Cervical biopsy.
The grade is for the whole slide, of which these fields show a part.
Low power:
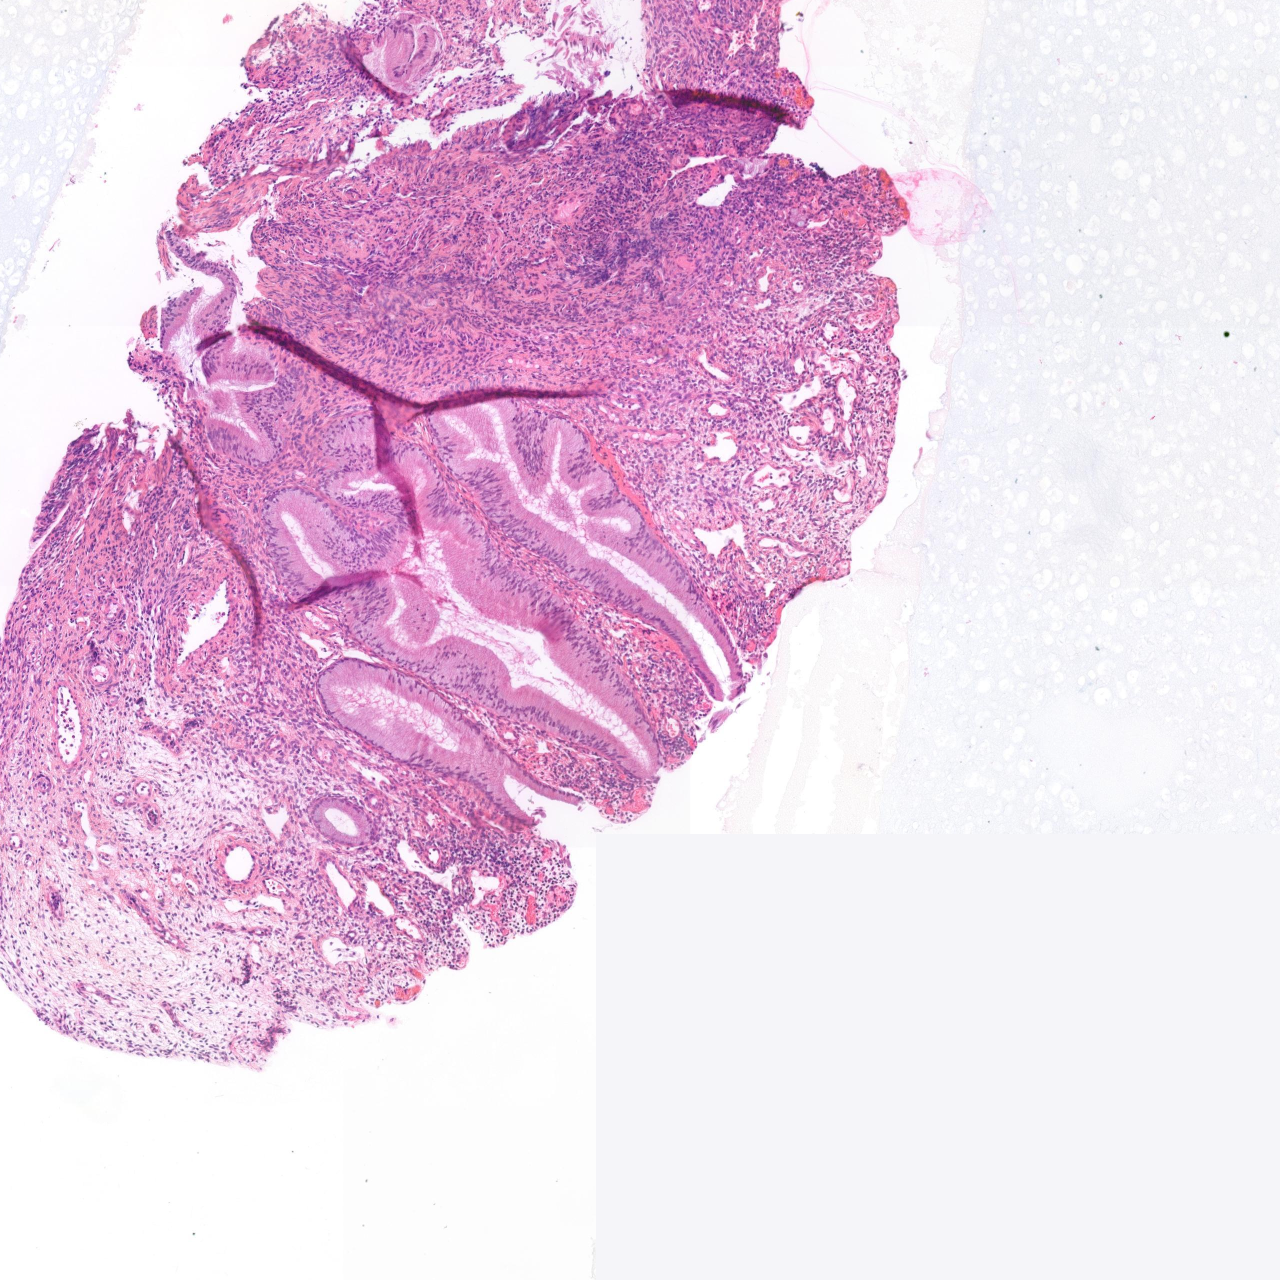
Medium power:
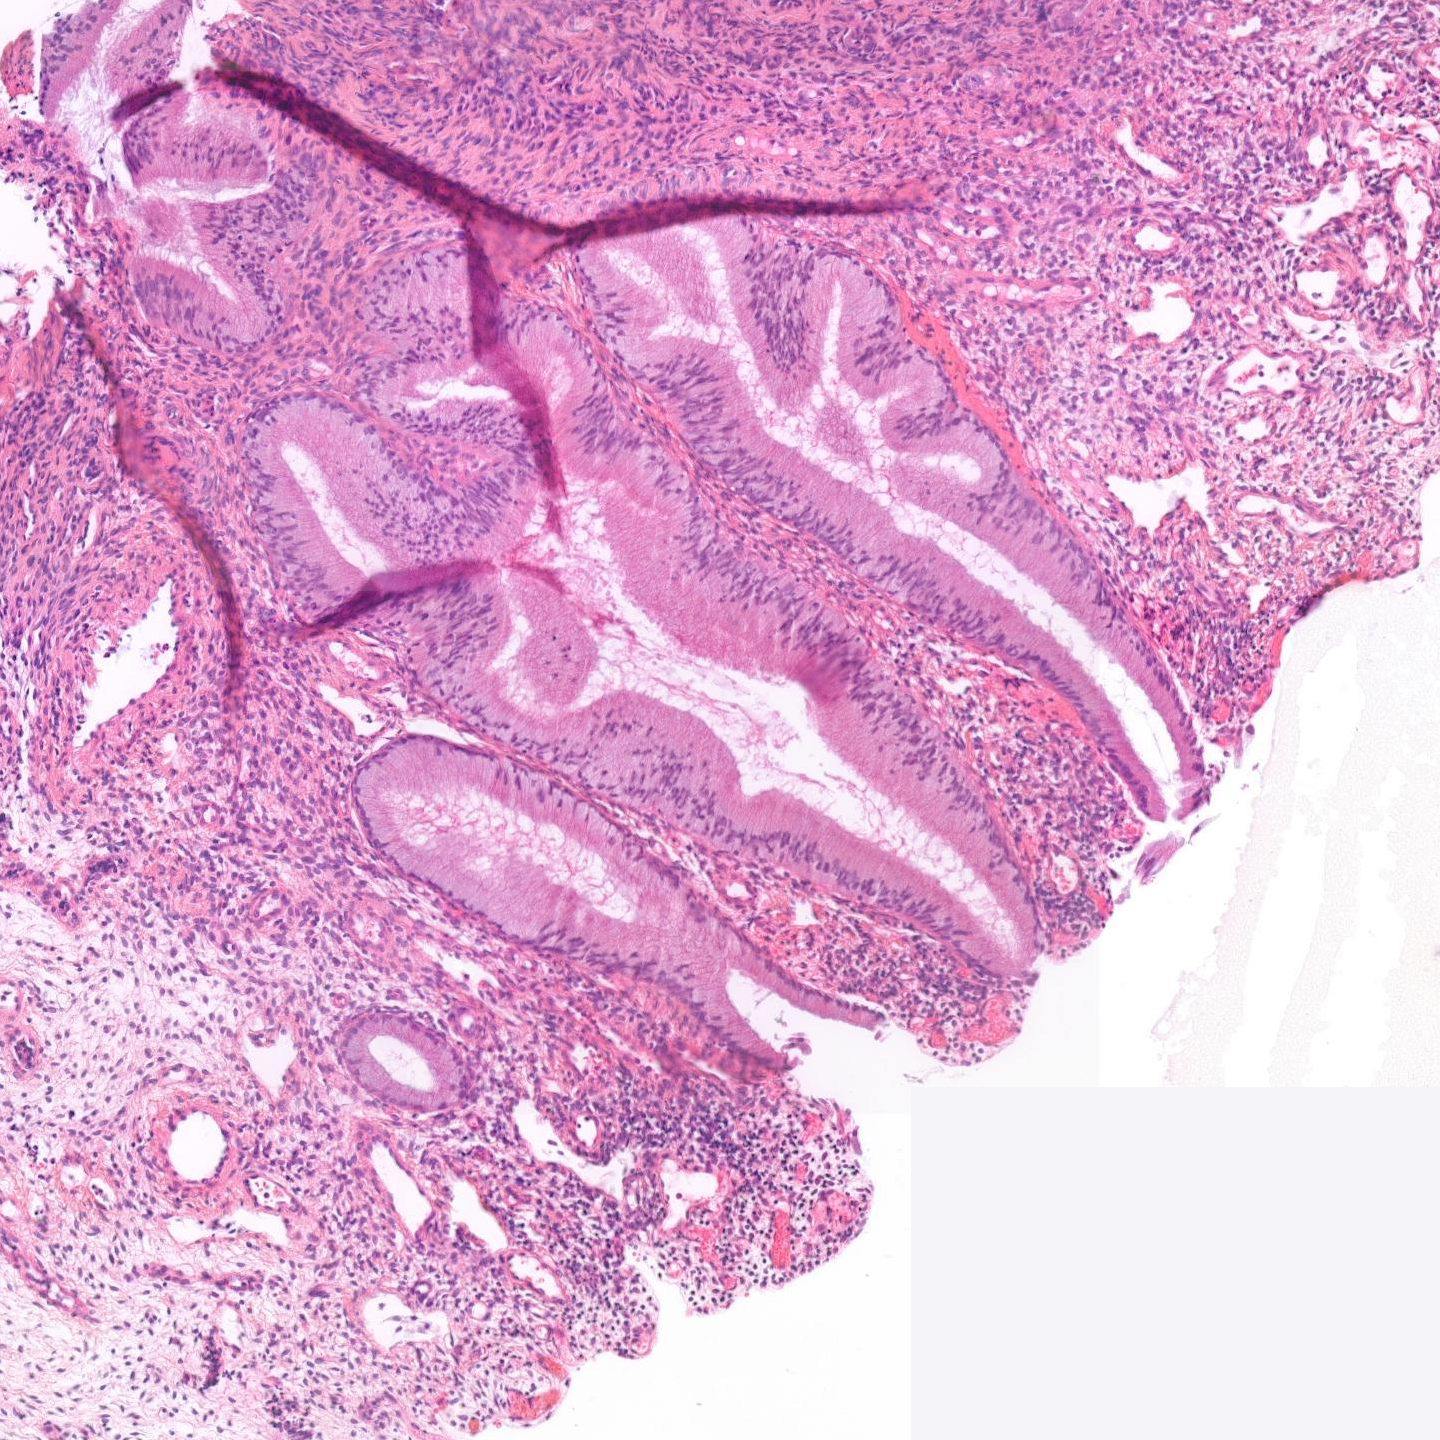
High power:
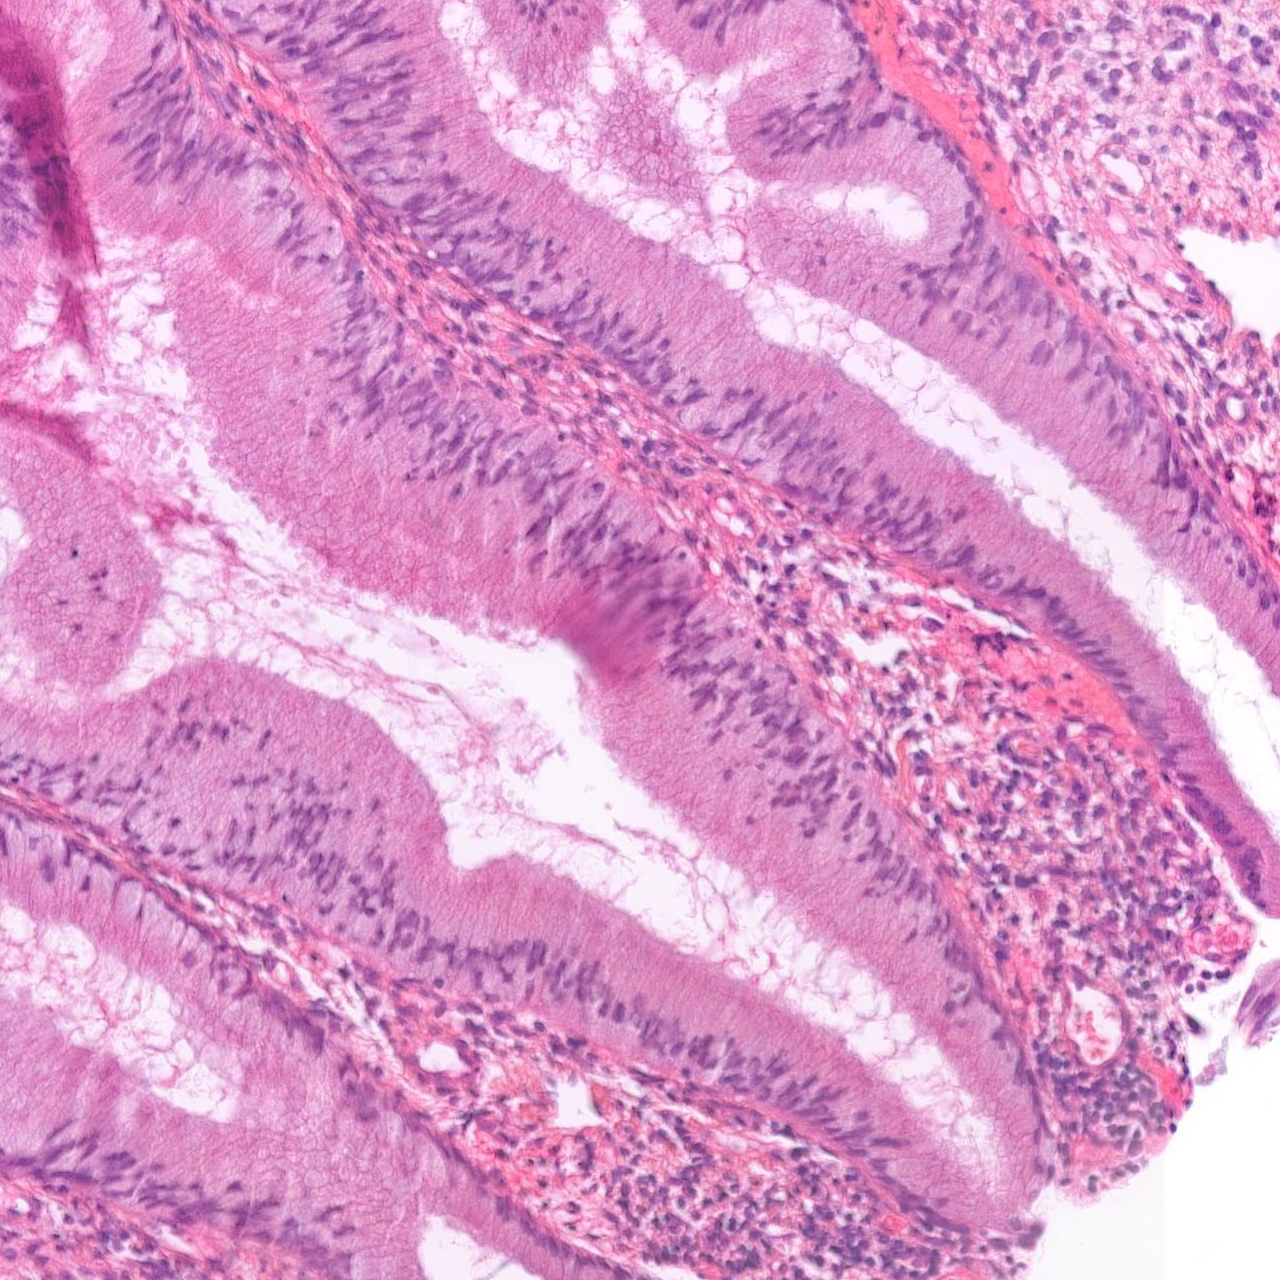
Slide grade: benign (normal or subnormal).